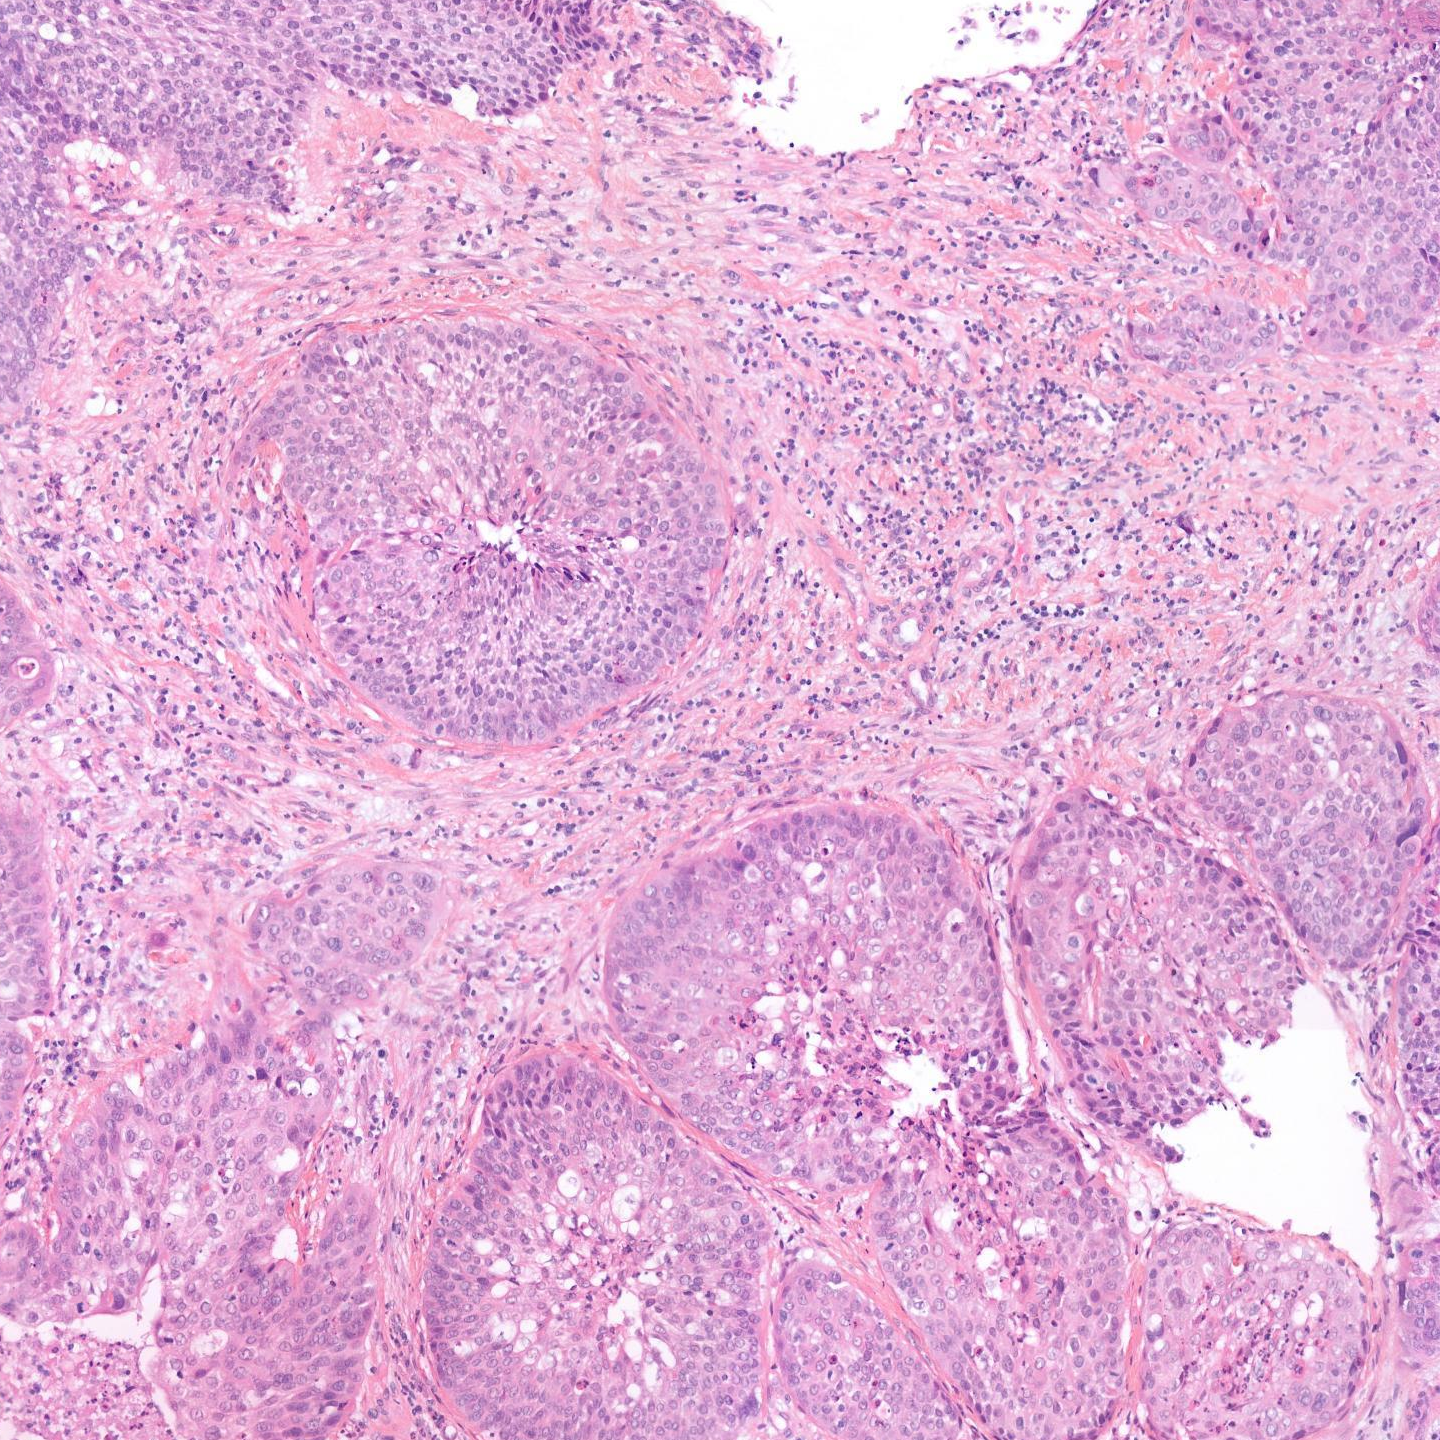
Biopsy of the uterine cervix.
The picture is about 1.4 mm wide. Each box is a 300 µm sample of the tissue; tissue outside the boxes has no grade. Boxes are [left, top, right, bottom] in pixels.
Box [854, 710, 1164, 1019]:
Invasive cancer (squamous carcinoma).